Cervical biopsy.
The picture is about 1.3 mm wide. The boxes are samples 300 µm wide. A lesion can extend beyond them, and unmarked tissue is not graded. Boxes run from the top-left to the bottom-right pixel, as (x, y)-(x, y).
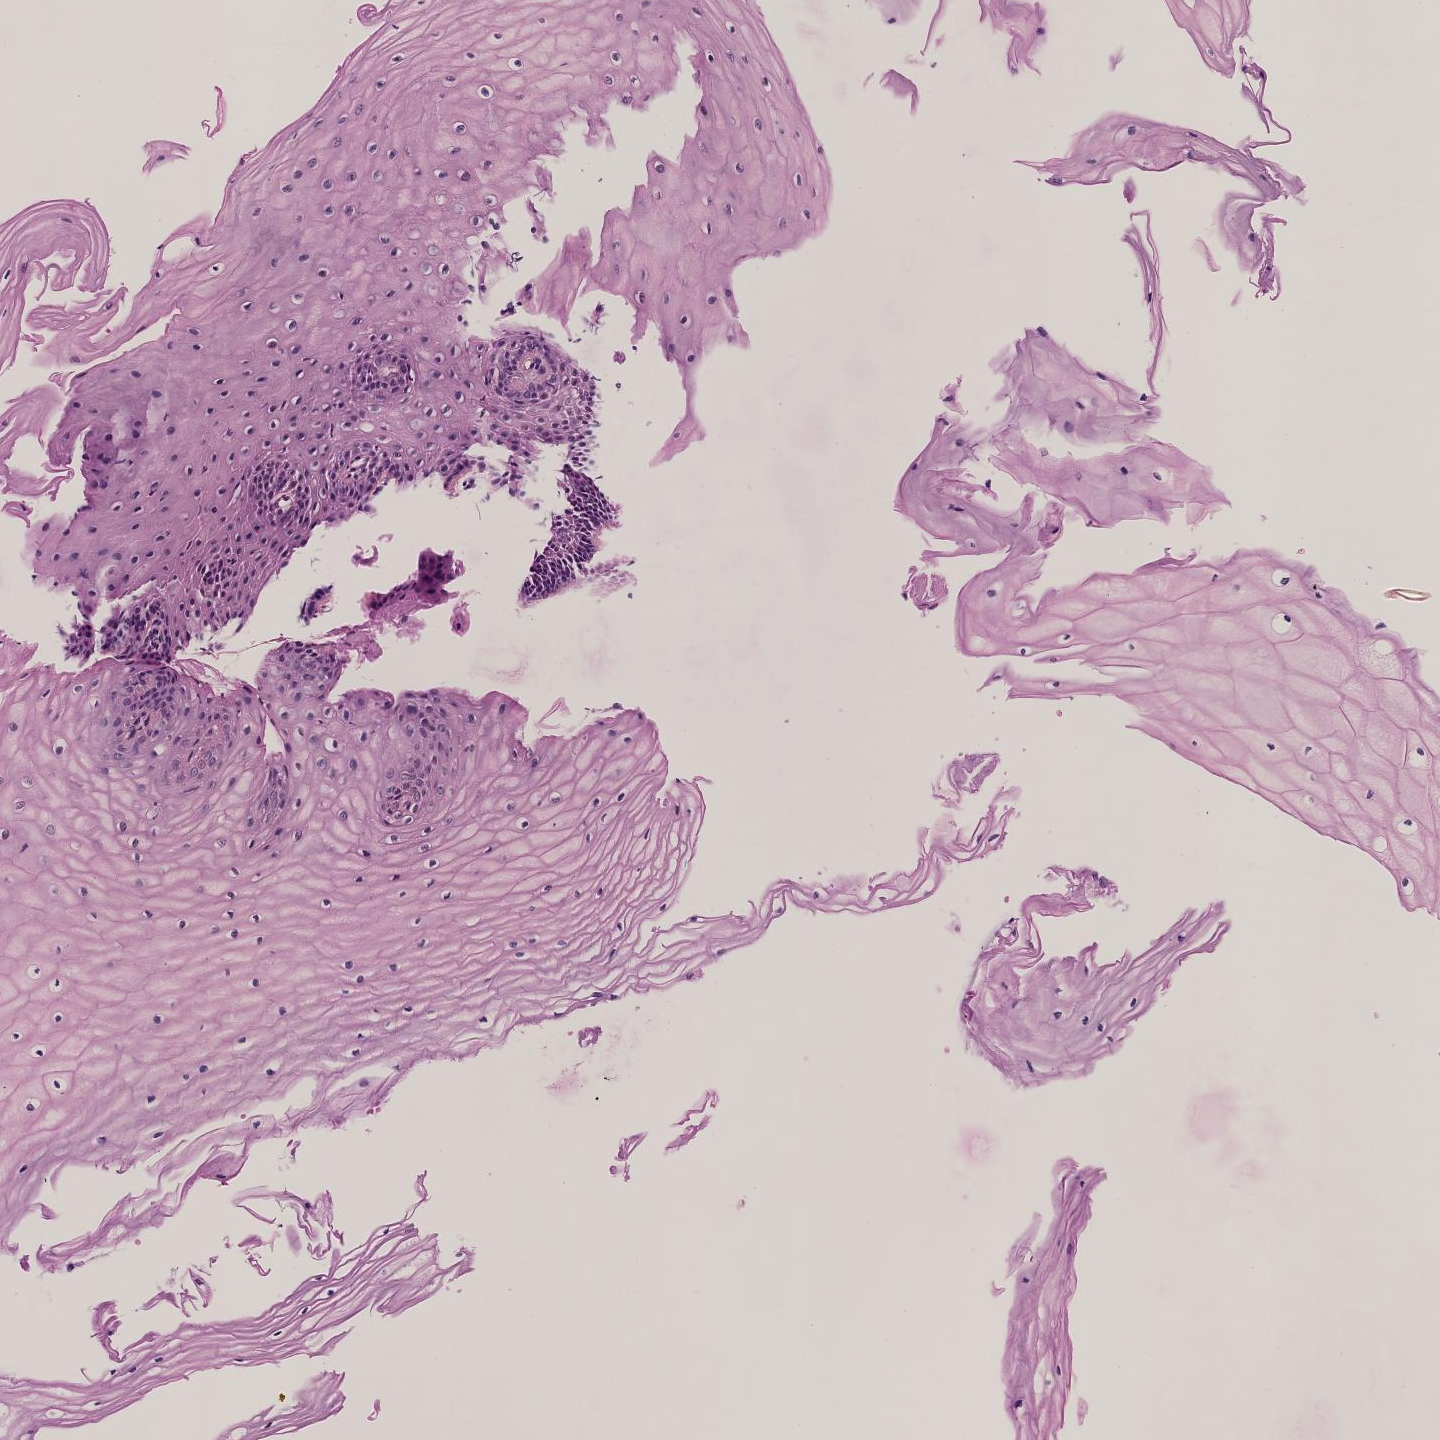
Benign: (144, 350)-(475, 681); (1062, 433)-(1394, 764); (237, 666)-(568, 997)